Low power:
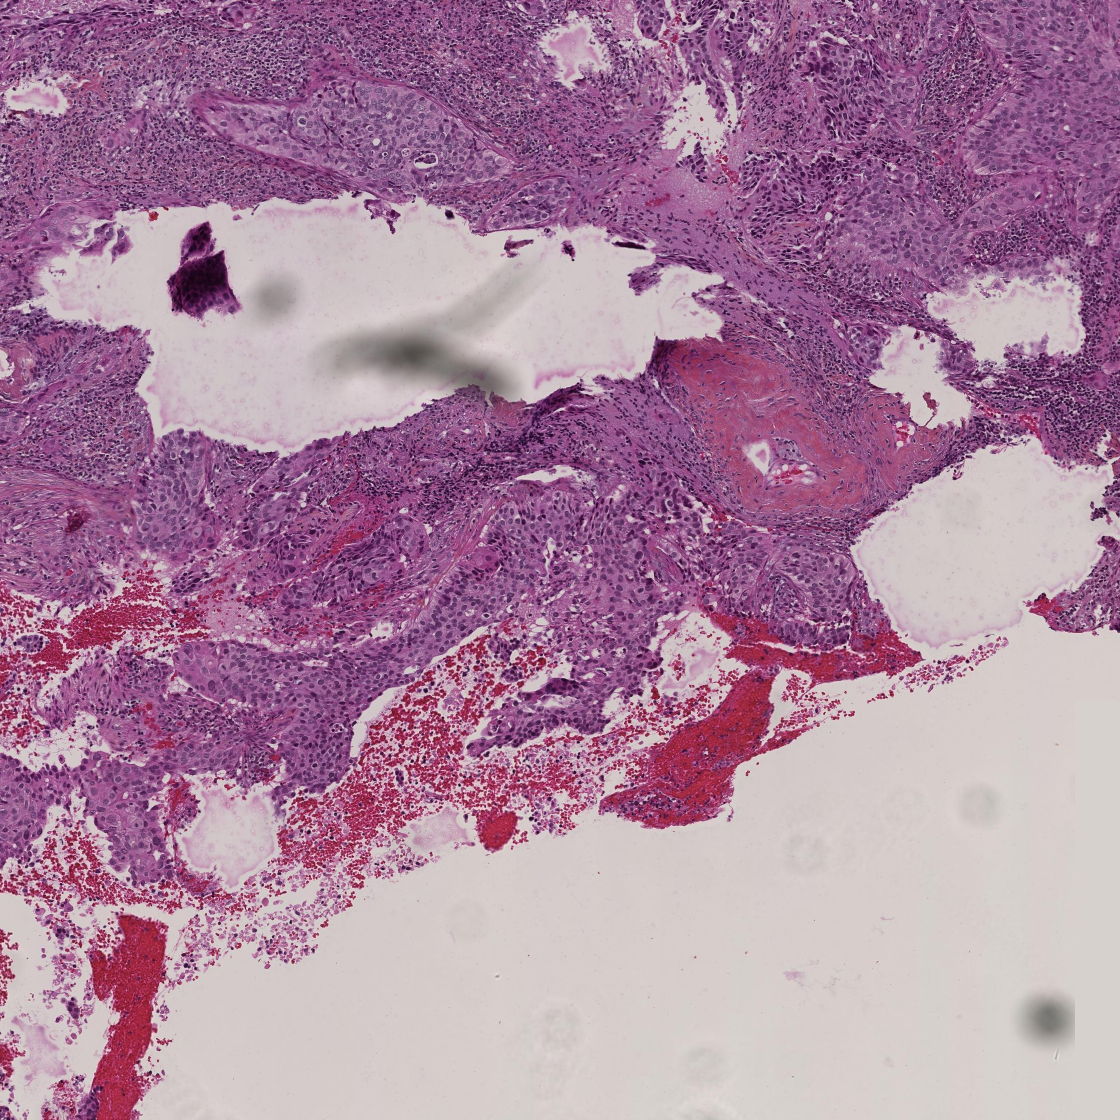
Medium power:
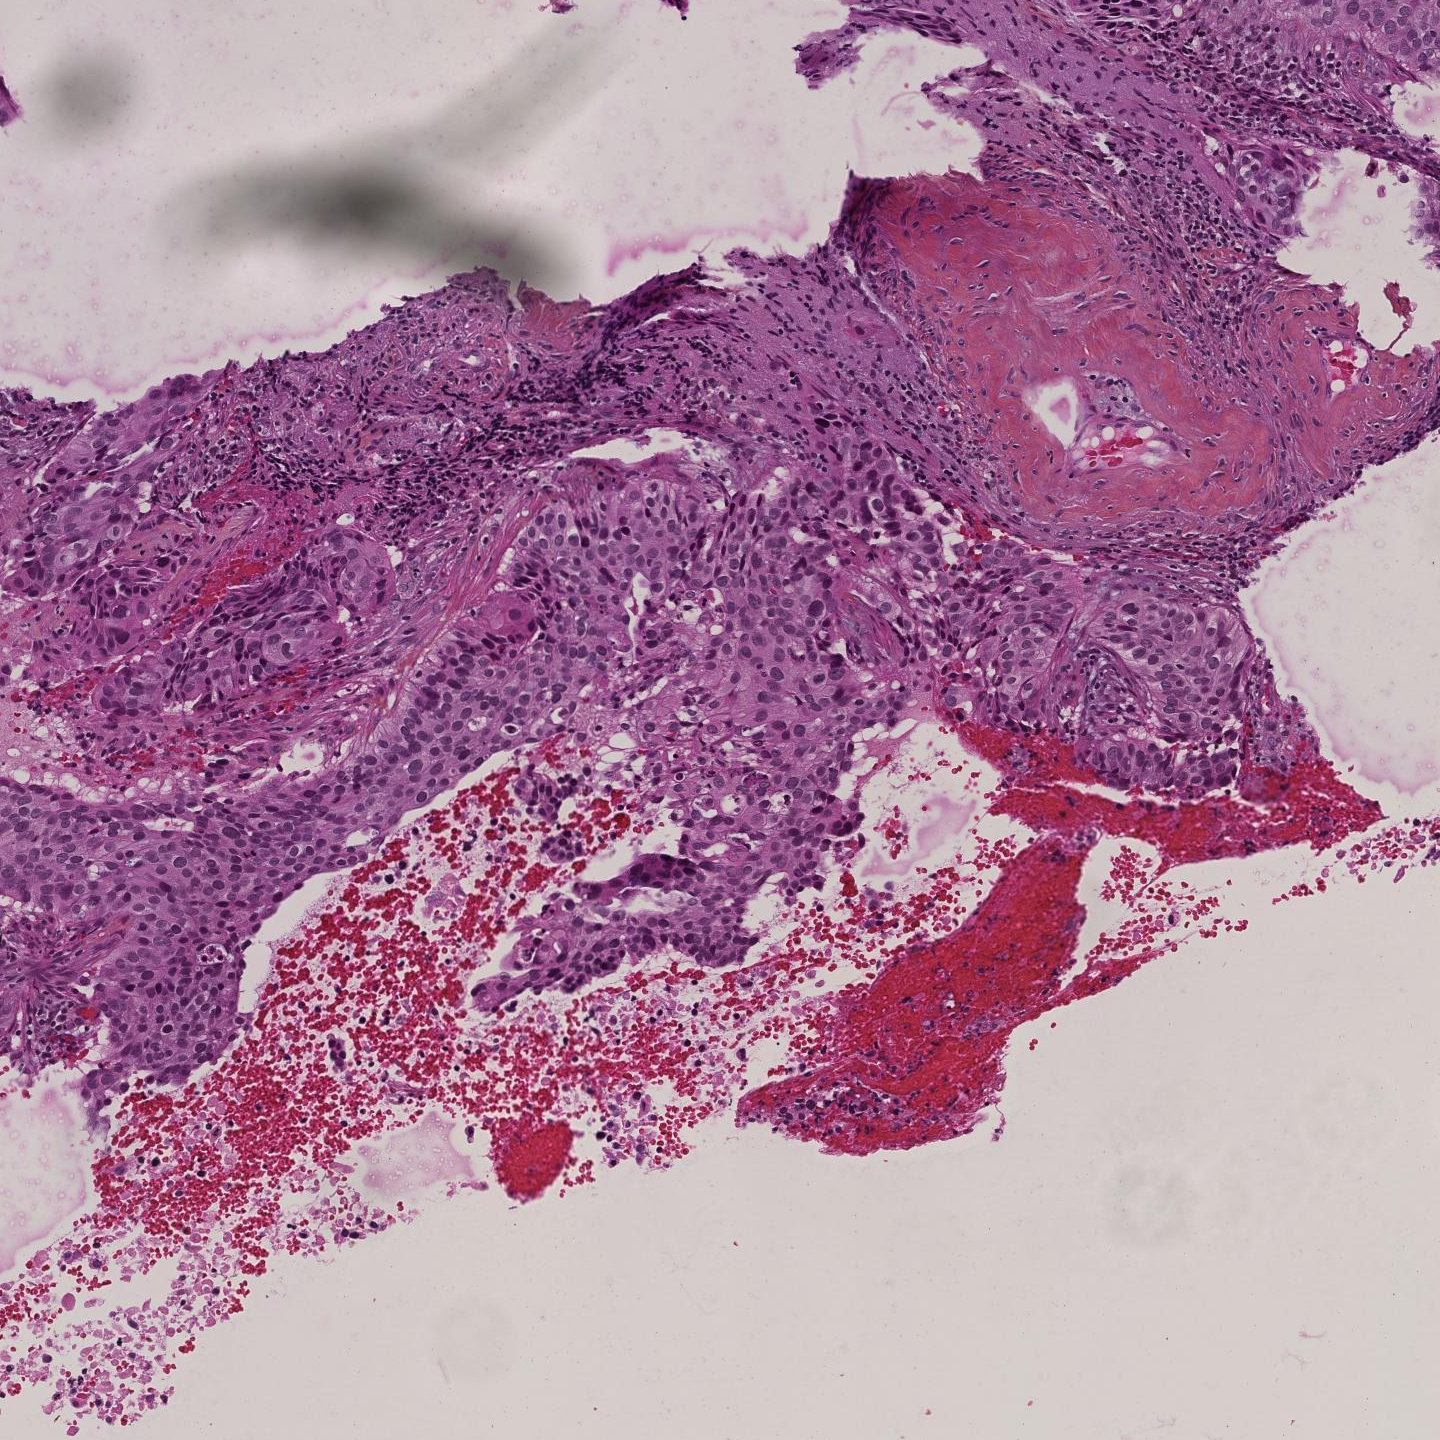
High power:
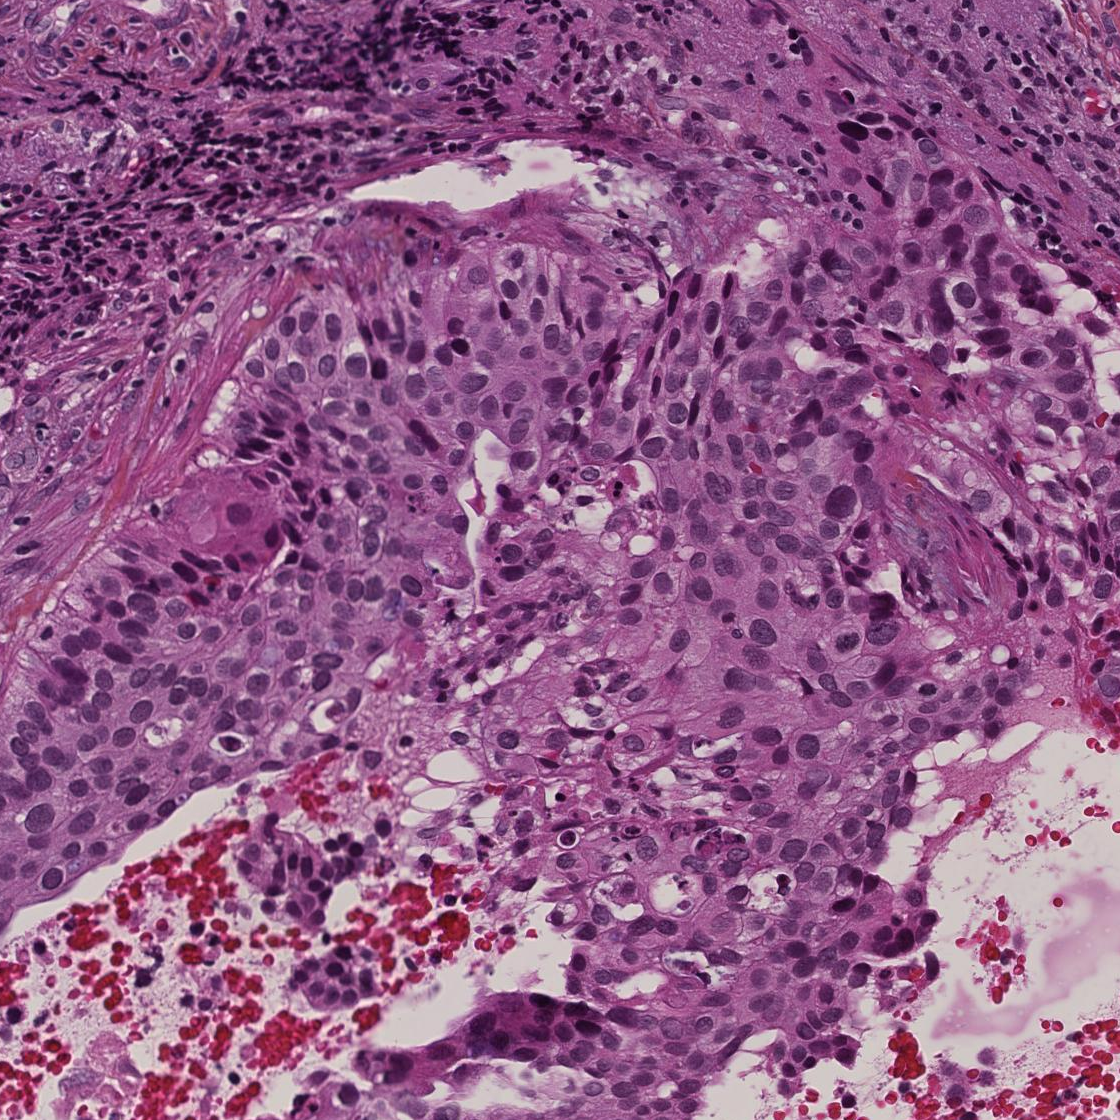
Biopsy of the uterine cervix.
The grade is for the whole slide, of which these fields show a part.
Most severe finding on the slide: invasive cancer (squamous carcinoma).